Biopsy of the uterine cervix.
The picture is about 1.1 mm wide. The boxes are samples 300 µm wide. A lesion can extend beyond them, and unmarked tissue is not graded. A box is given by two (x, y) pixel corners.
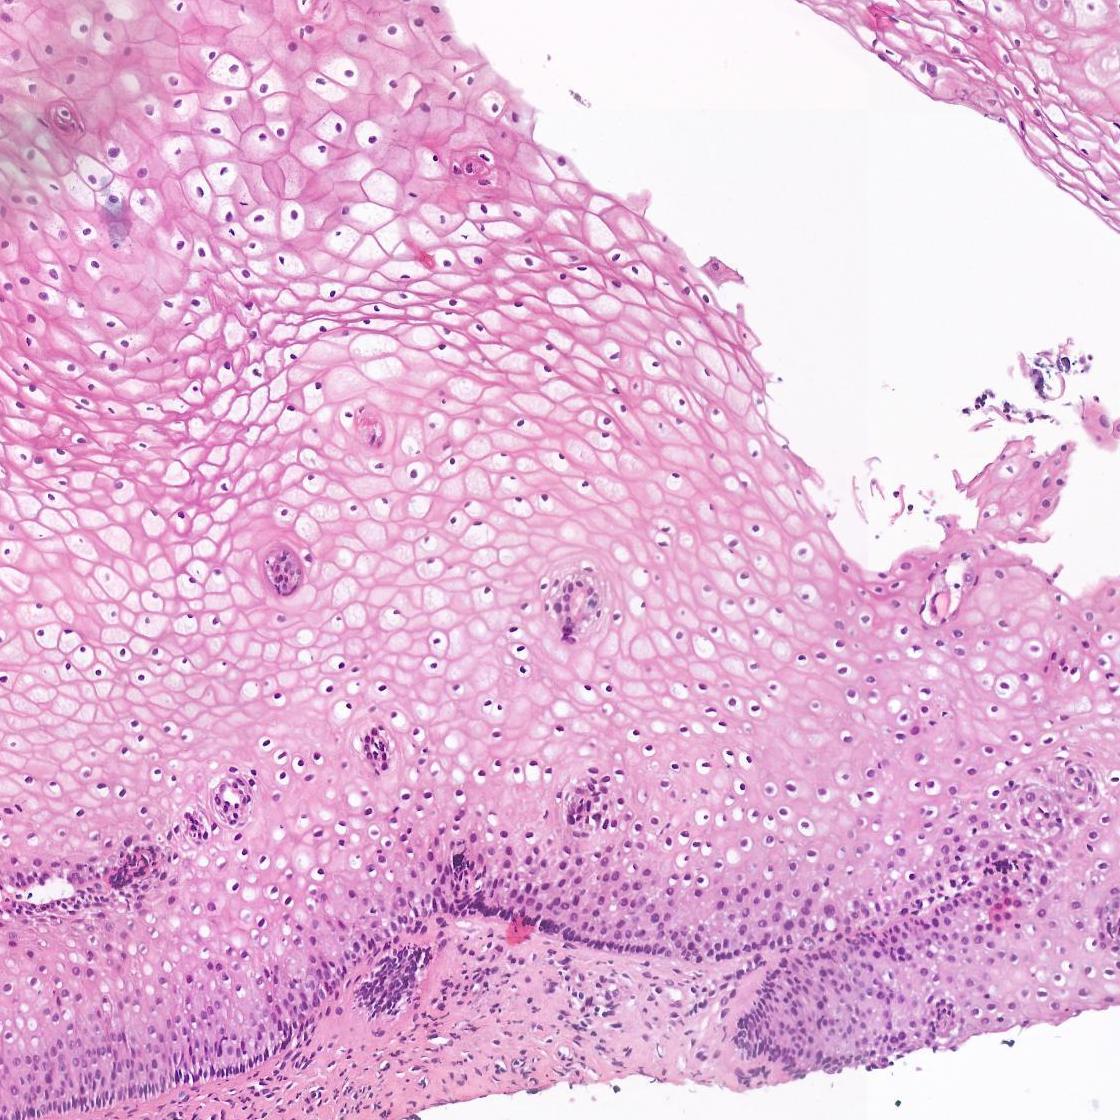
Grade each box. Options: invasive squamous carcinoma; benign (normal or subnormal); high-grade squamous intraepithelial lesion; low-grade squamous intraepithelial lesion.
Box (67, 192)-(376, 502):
Benign (normal or subnormal).
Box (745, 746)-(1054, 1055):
Benign (normal or subnormal).
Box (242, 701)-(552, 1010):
Benign (normal or subnormal).